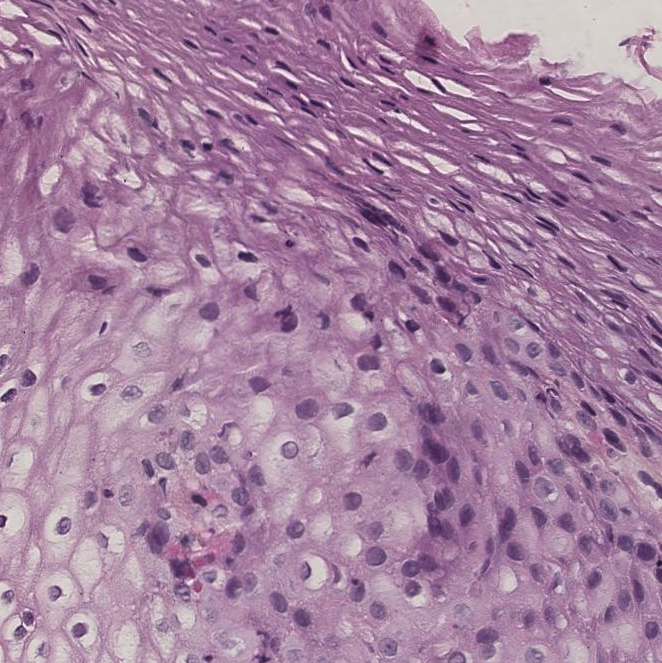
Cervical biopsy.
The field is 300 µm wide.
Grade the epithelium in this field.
Low-grade squamous intraepithelial lesion.